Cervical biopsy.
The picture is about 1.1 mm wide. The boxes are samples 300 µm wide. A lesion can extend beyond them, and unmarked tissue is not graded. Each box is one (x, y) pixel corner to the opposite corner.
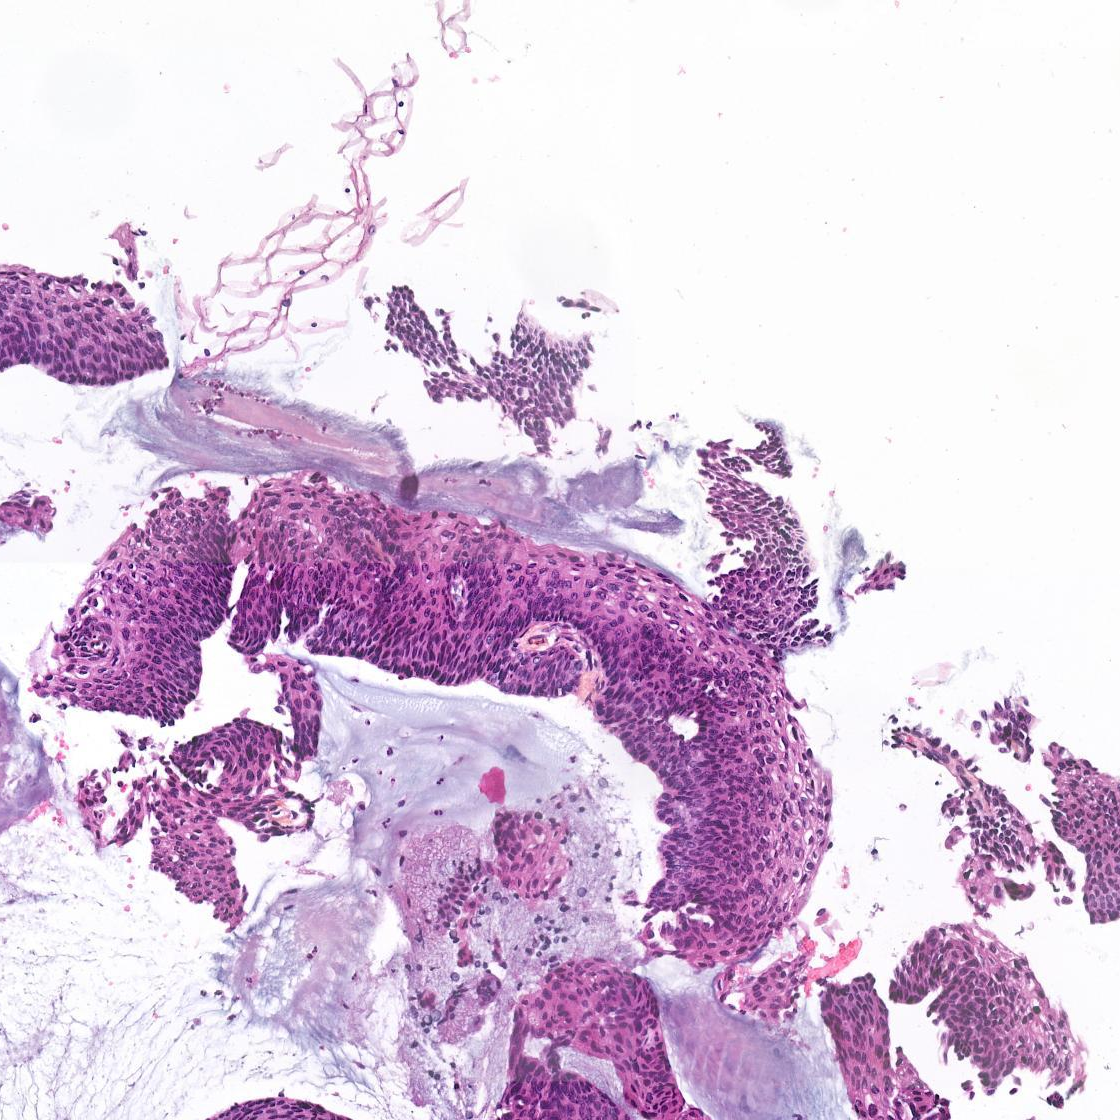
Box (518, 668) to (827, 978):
HSIL (high-grade squamous intraepithelial lesion).
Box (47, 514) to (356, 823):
HSIL (high-grade squamous intraepithelial lesion).